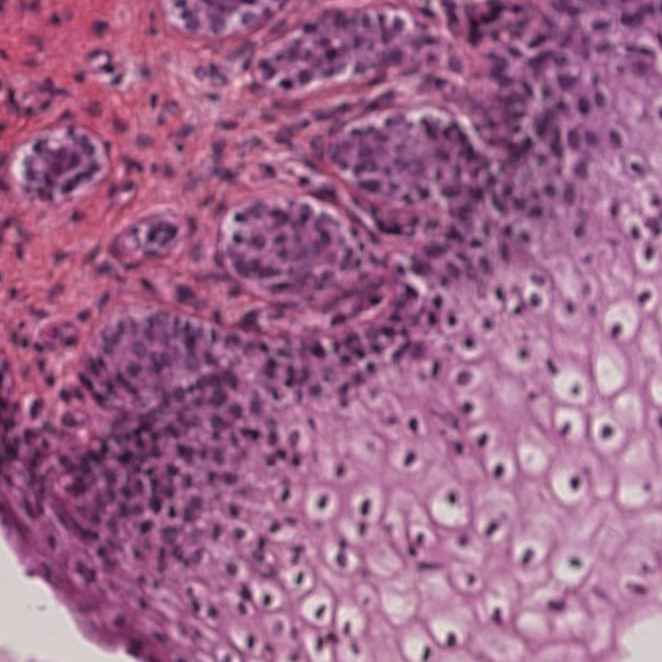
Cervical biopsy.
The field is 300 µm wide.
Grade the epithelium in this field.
Benign (normal or subnormal).